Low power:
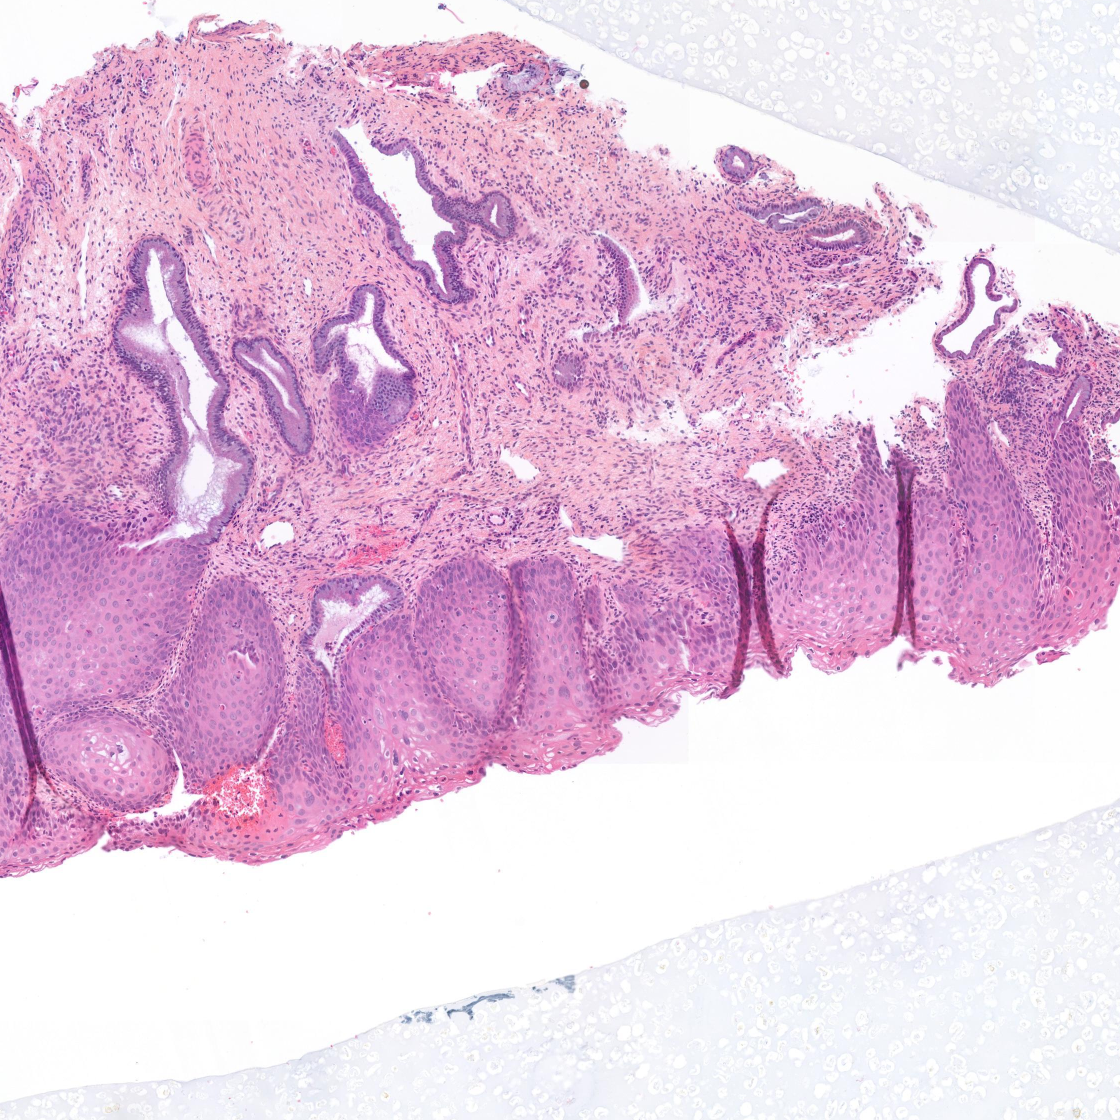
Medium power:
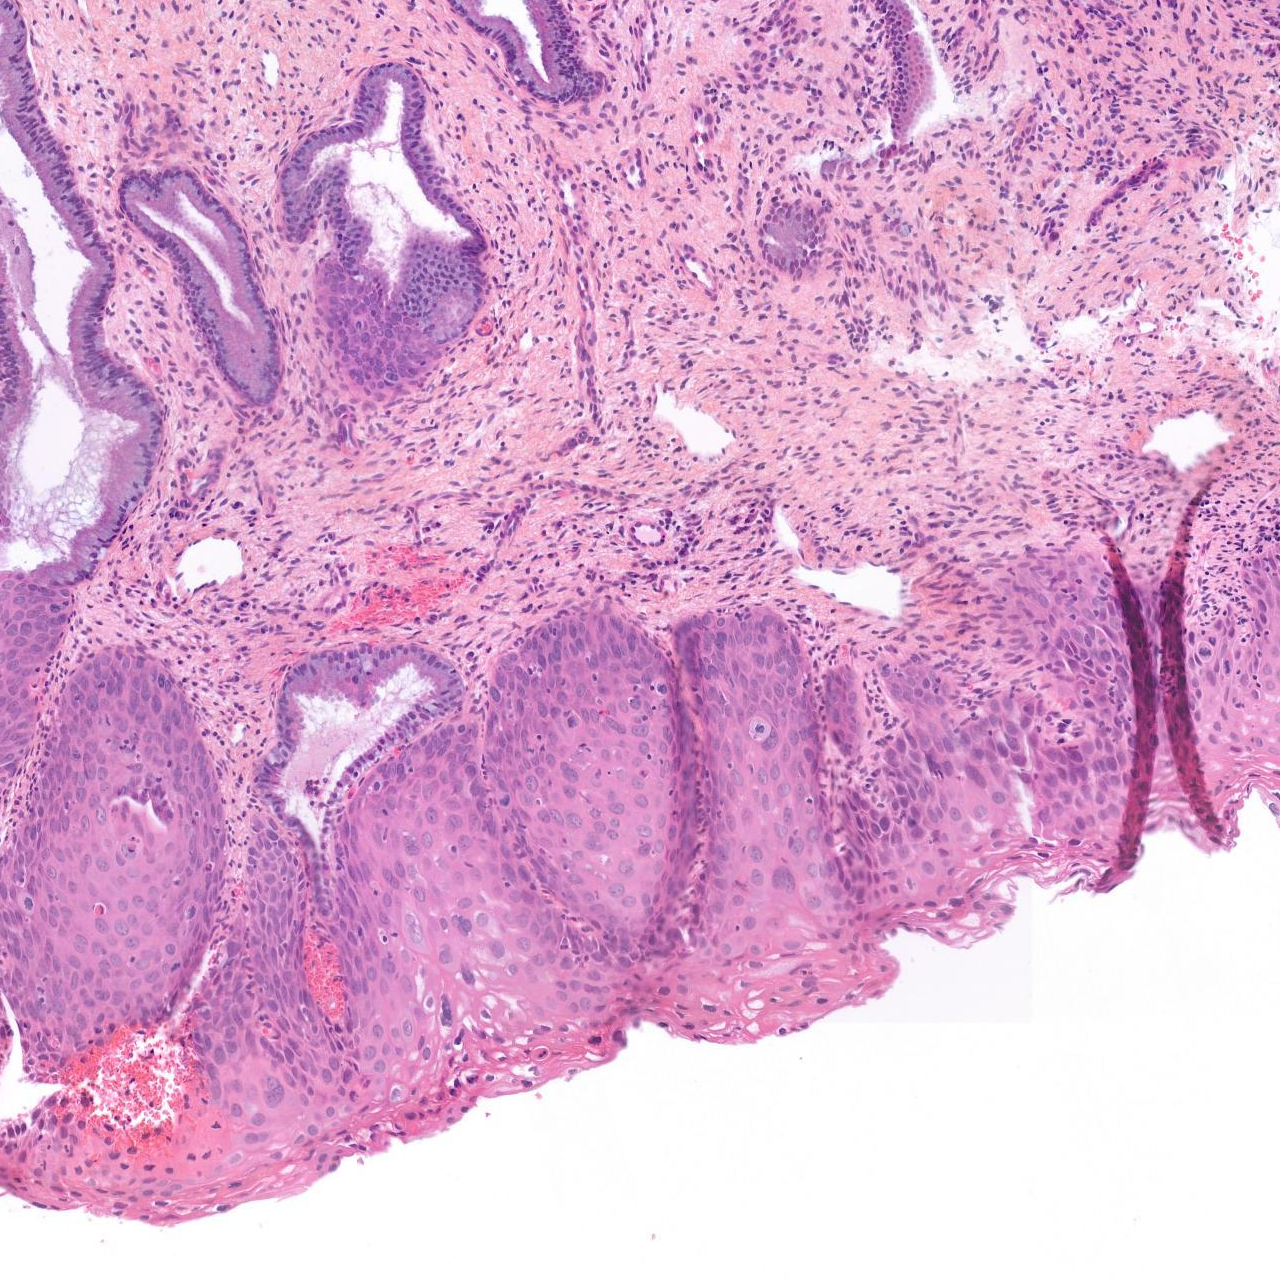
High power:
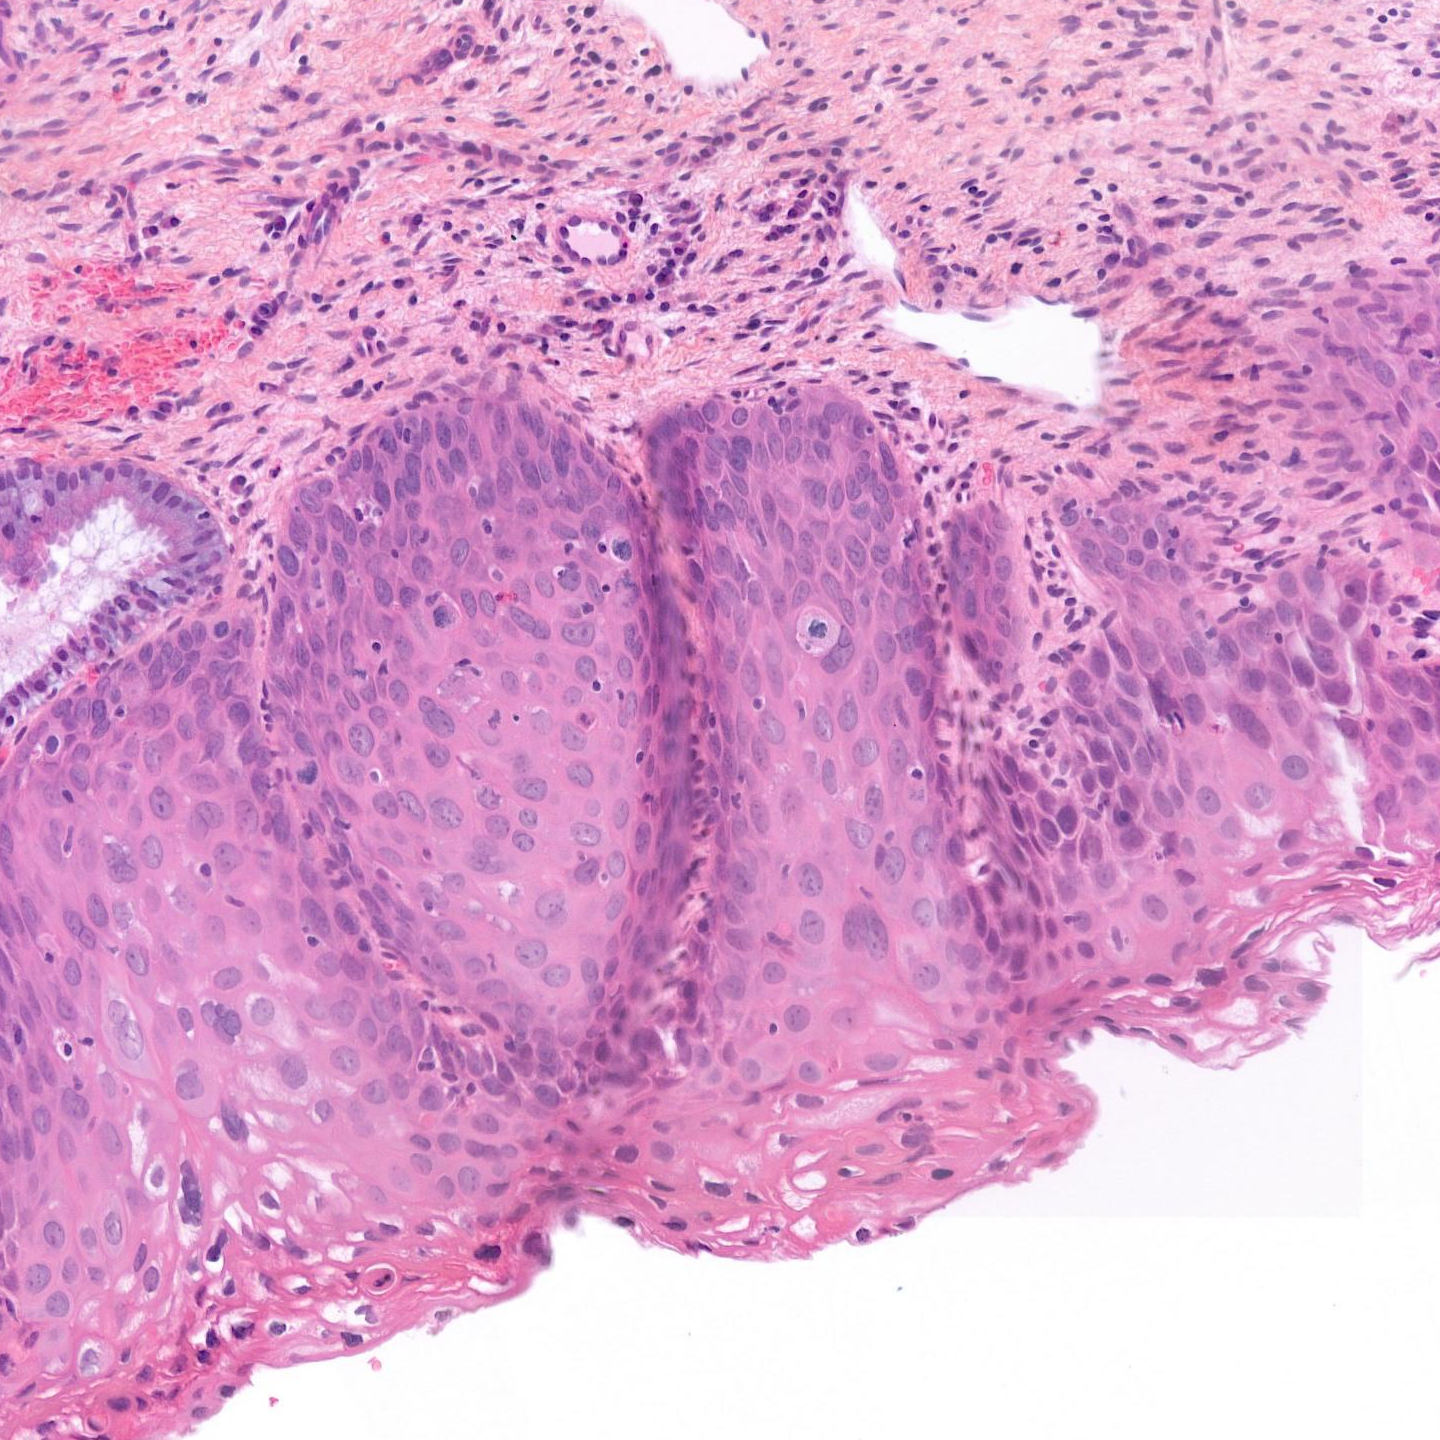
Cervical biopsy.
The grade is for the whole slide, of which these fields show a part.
LSIL (low-grade squamous intraepithelial lesion).